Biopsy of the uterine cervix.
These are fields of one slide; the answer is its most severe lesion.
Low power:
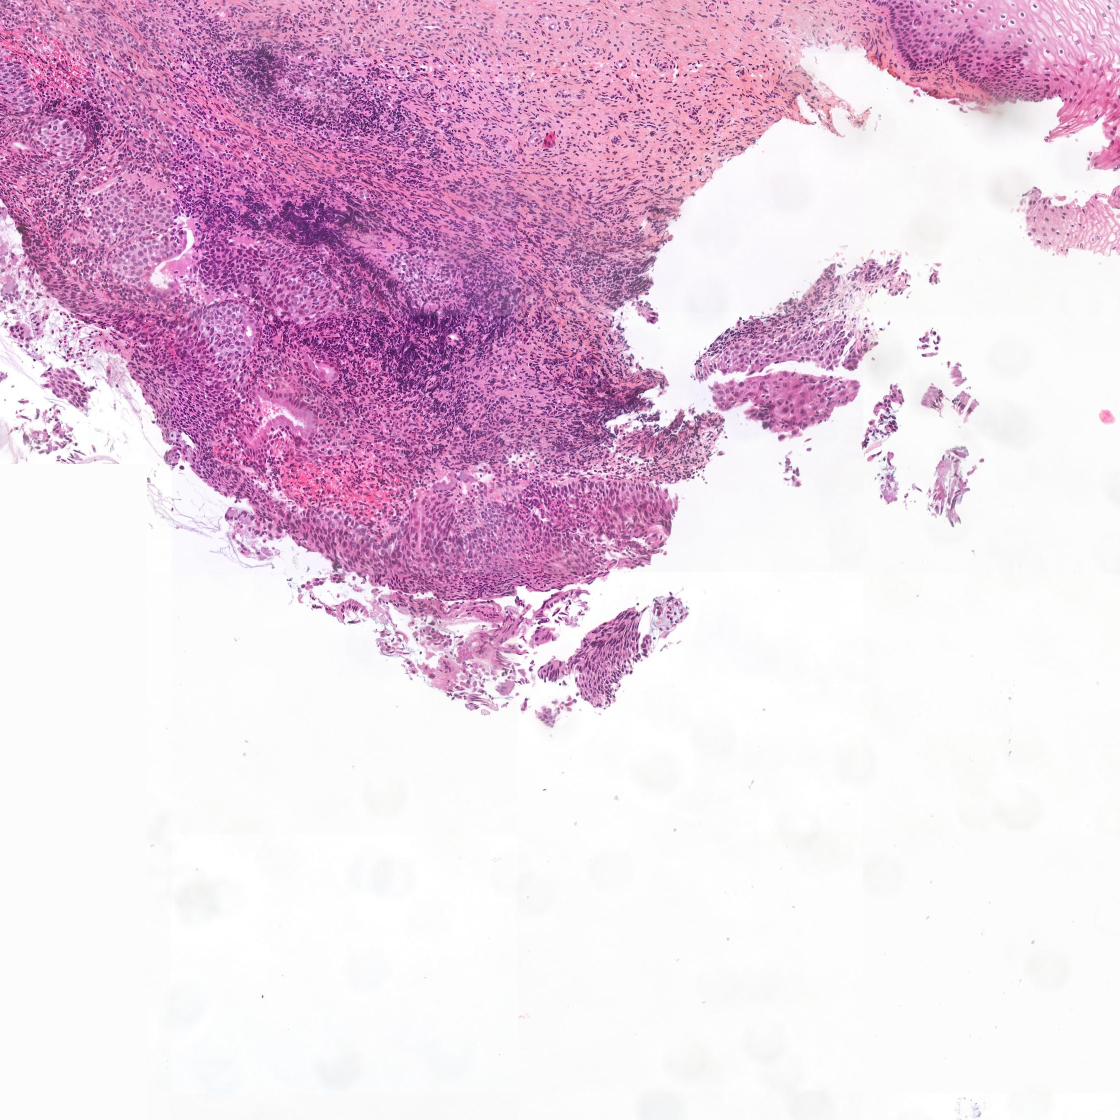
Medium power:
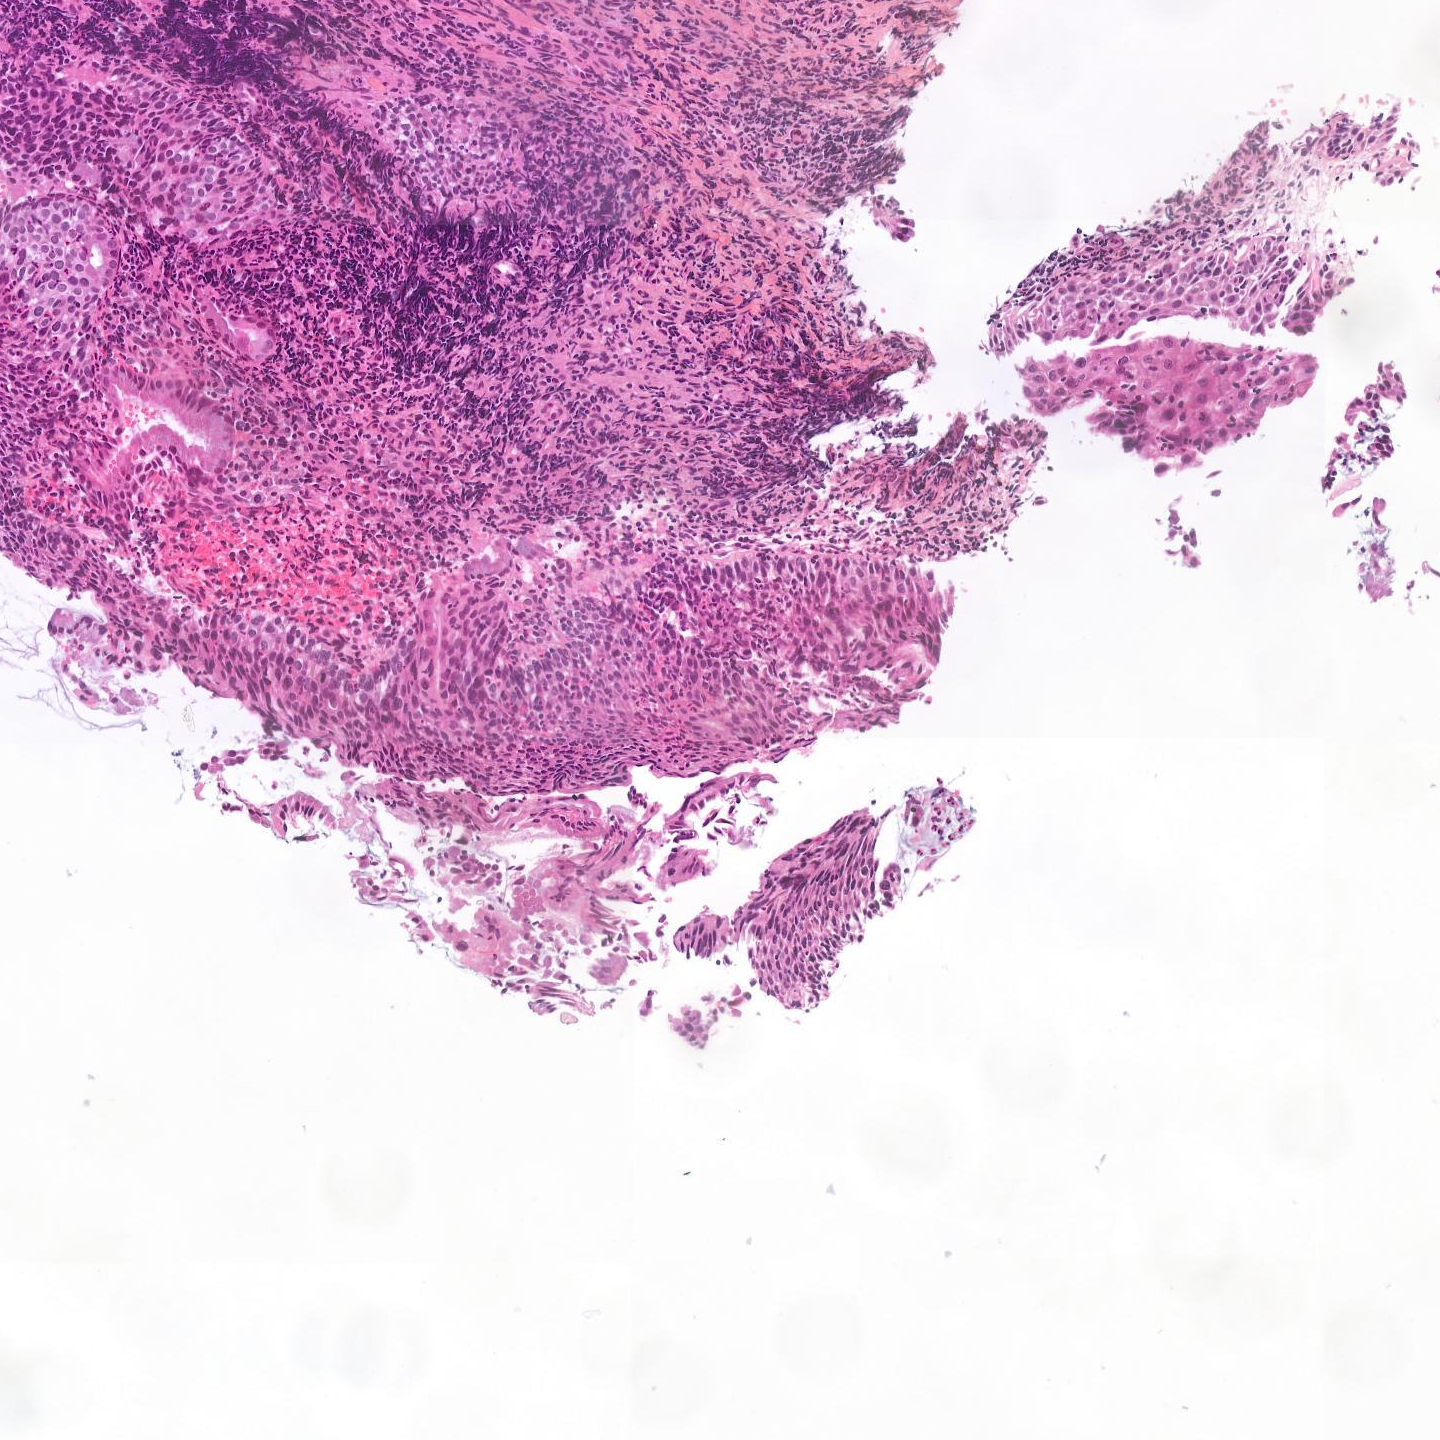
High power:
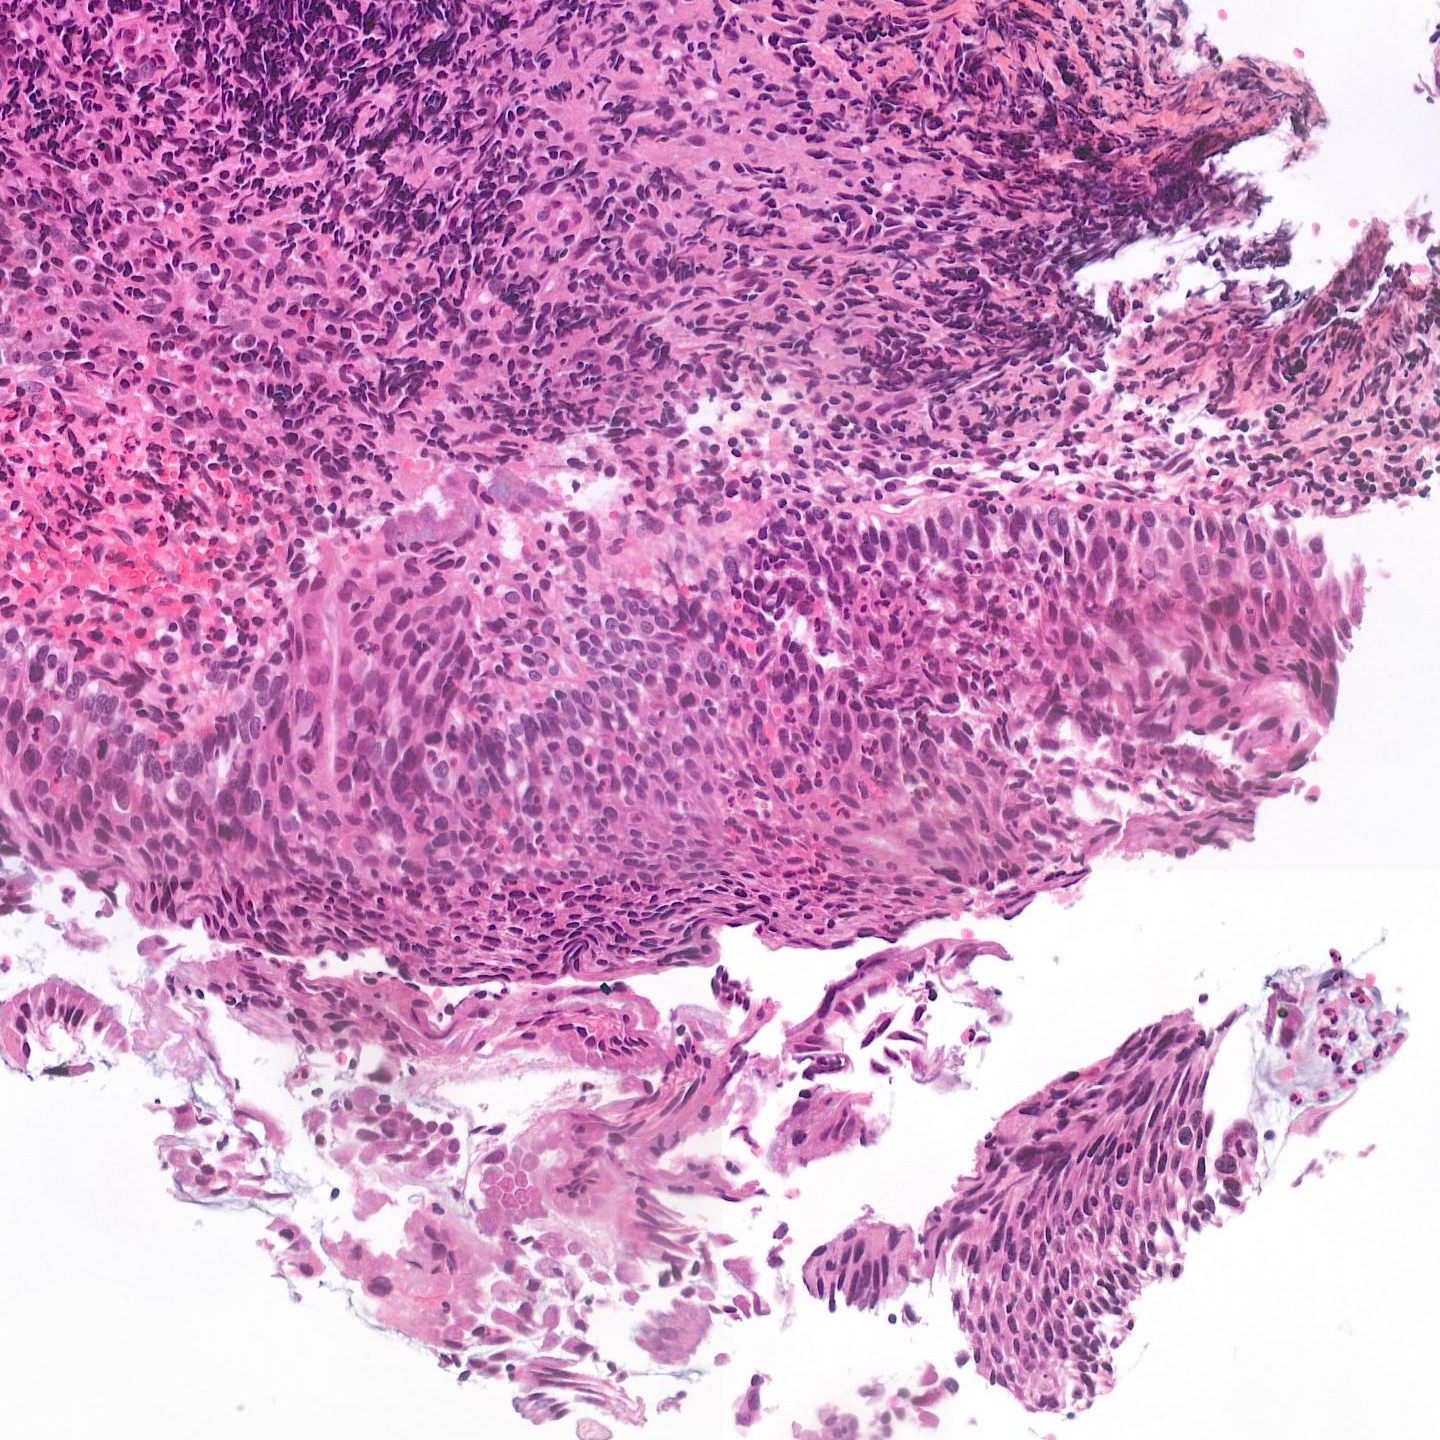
Most severe finding on the slide: HSIL (high-grade squamous intraepithelial lesion).